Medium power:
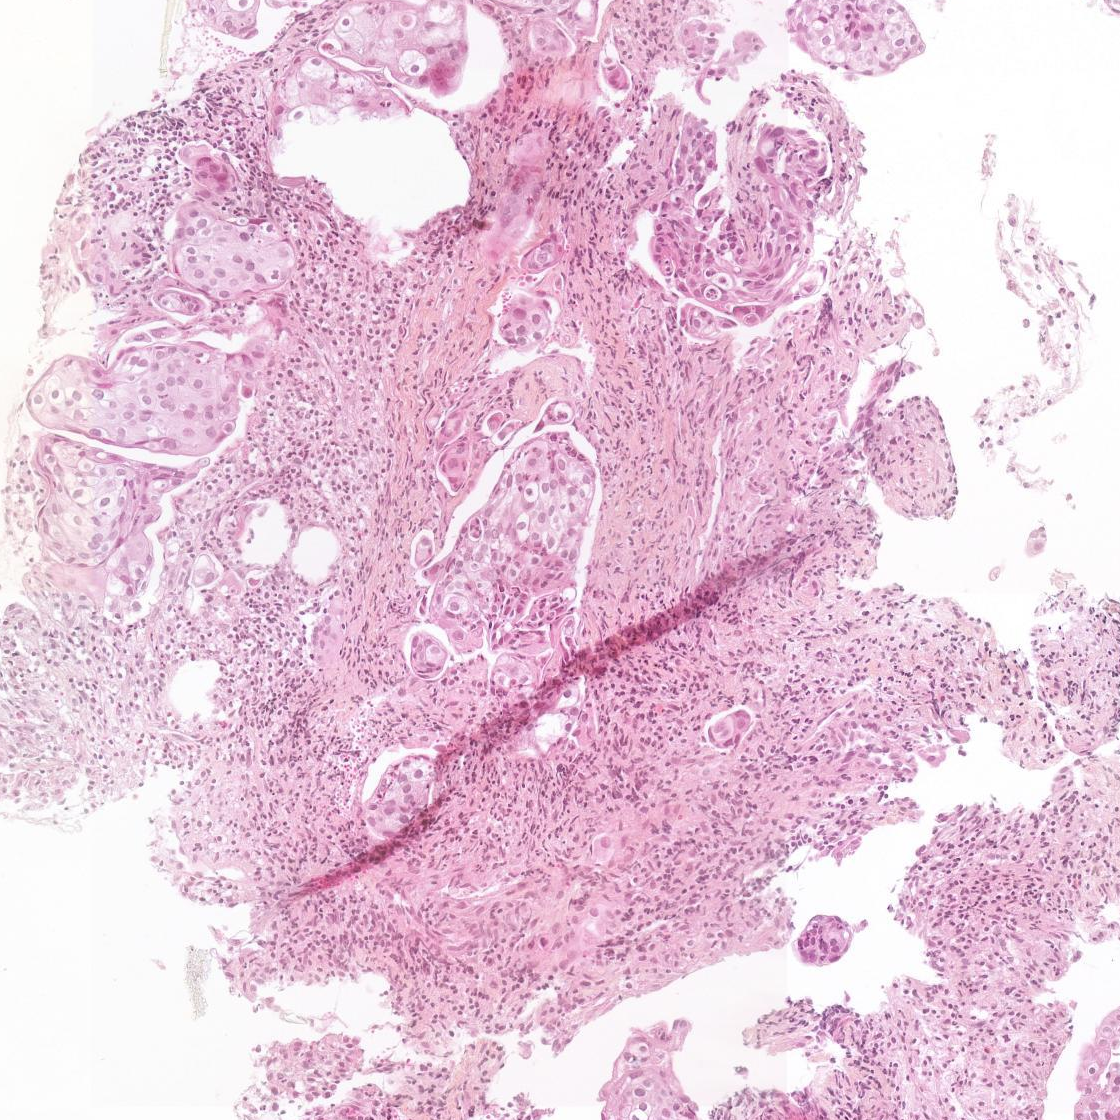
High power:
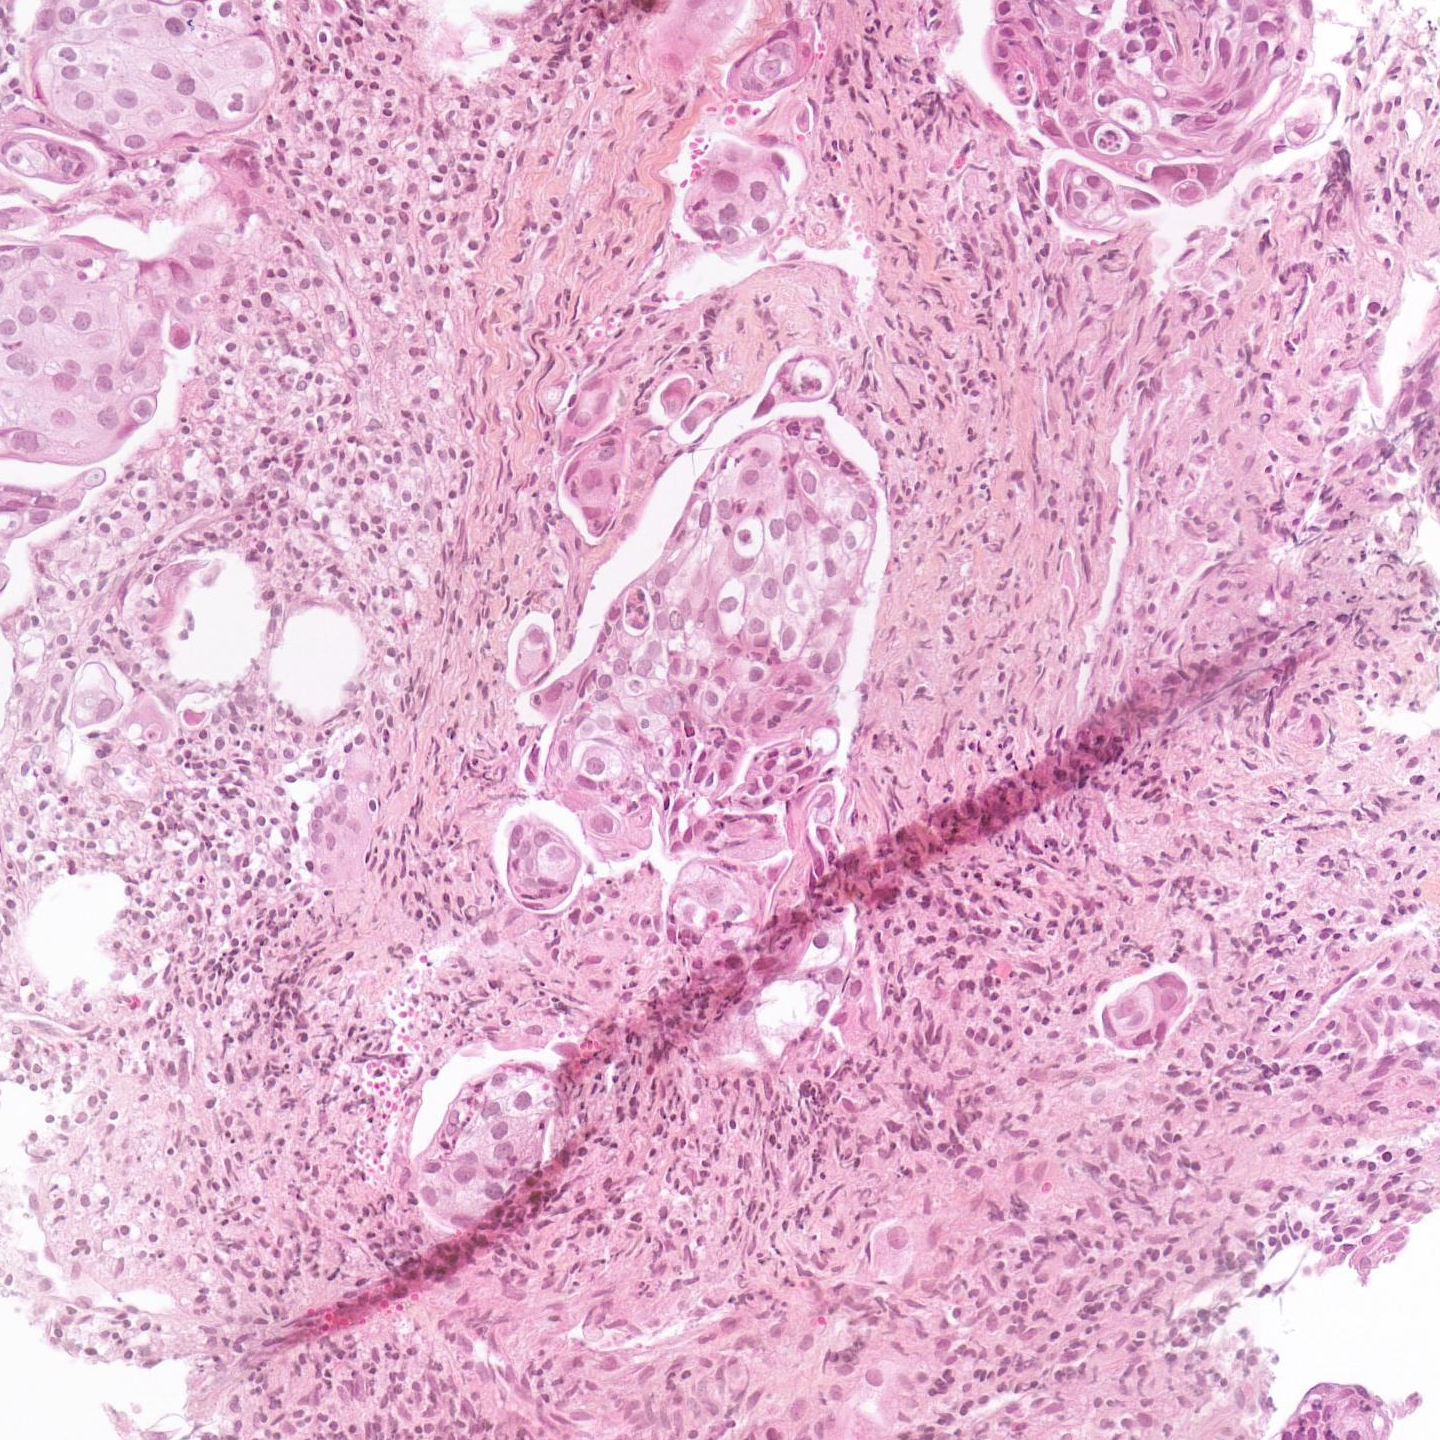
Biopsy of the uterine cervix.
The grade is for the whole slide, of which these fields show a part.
Invasive cancer (squamous carcinoma).